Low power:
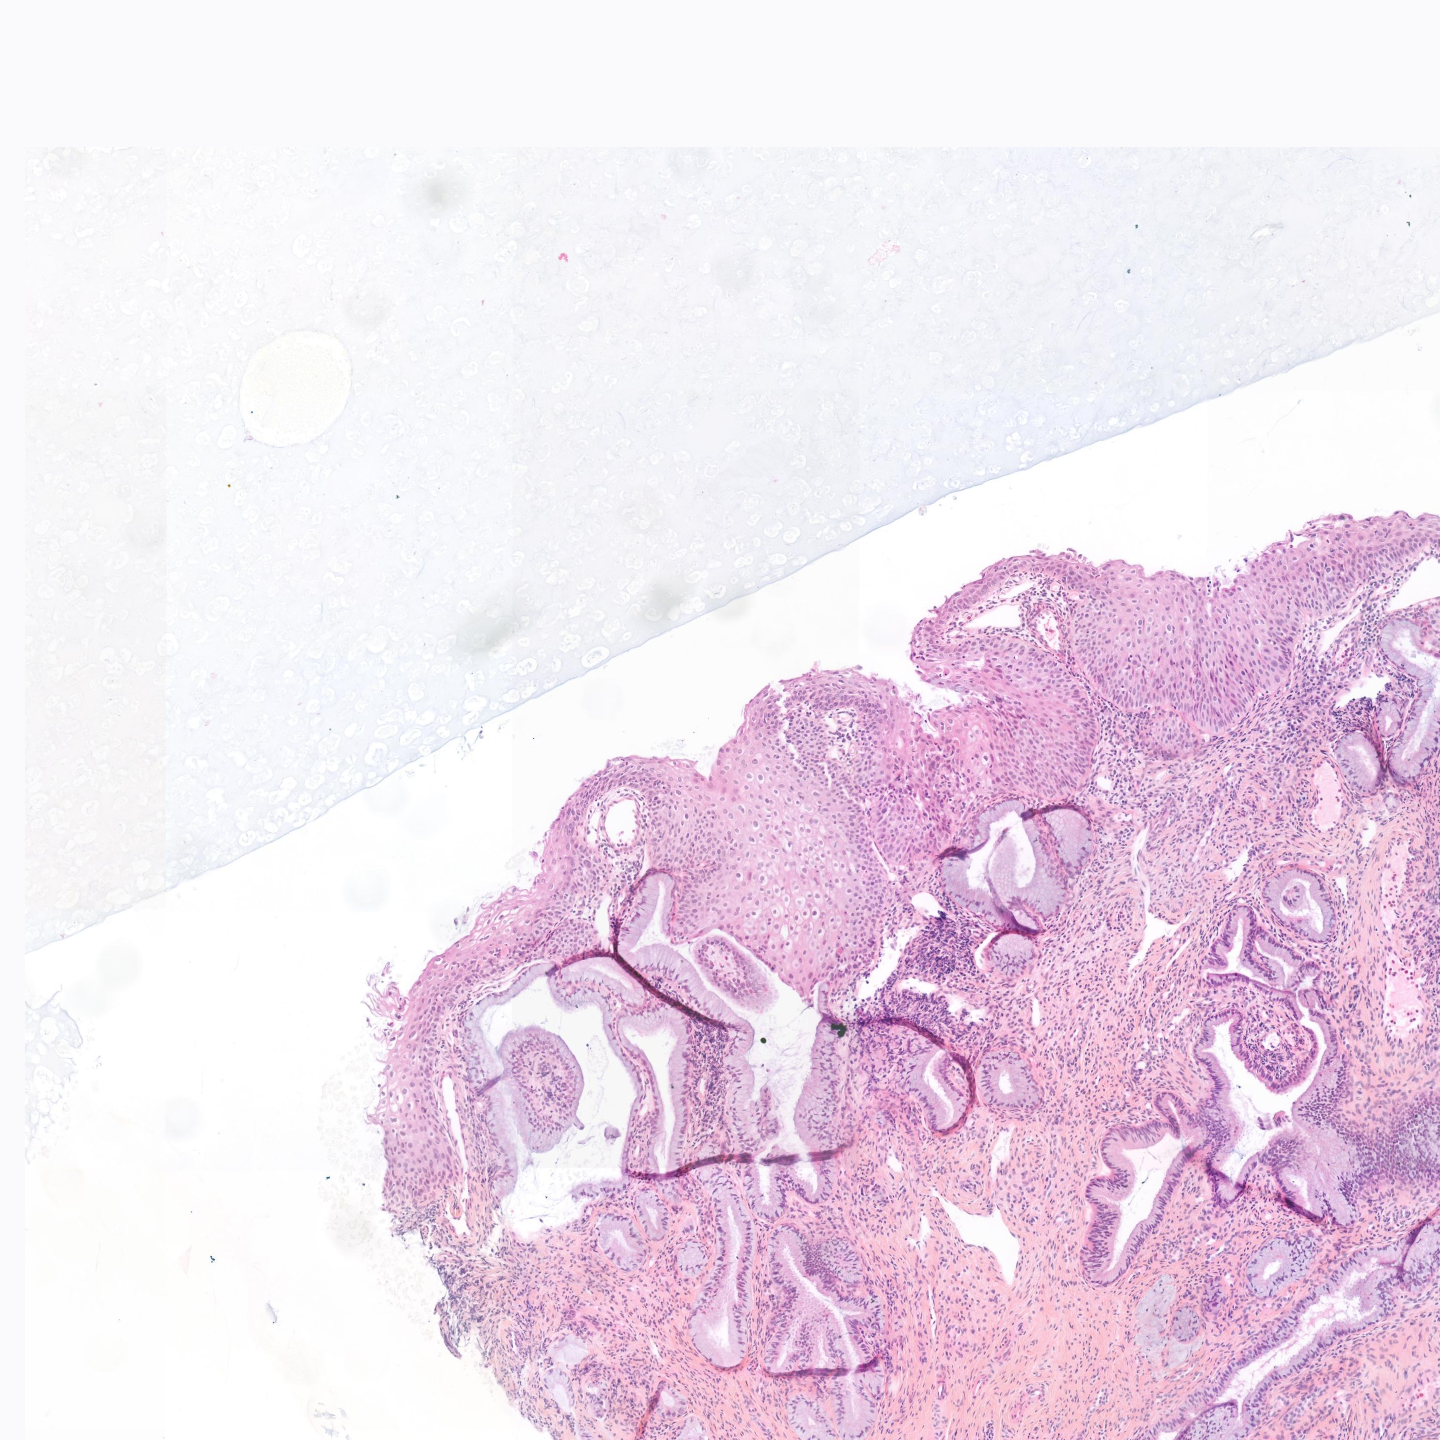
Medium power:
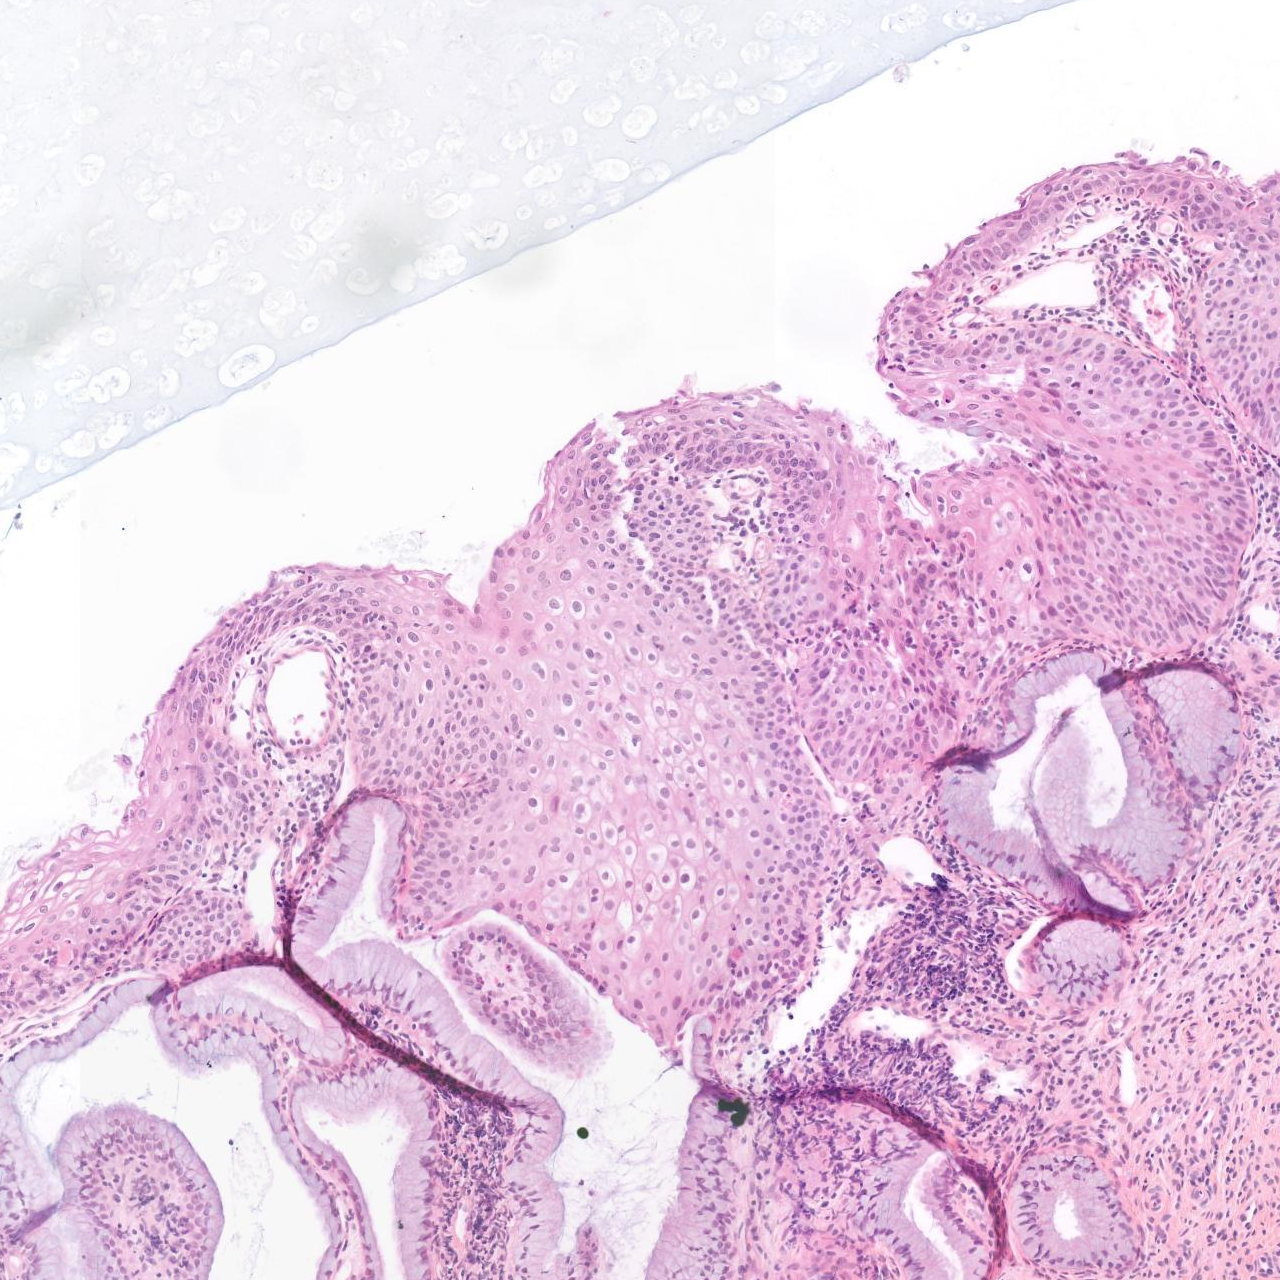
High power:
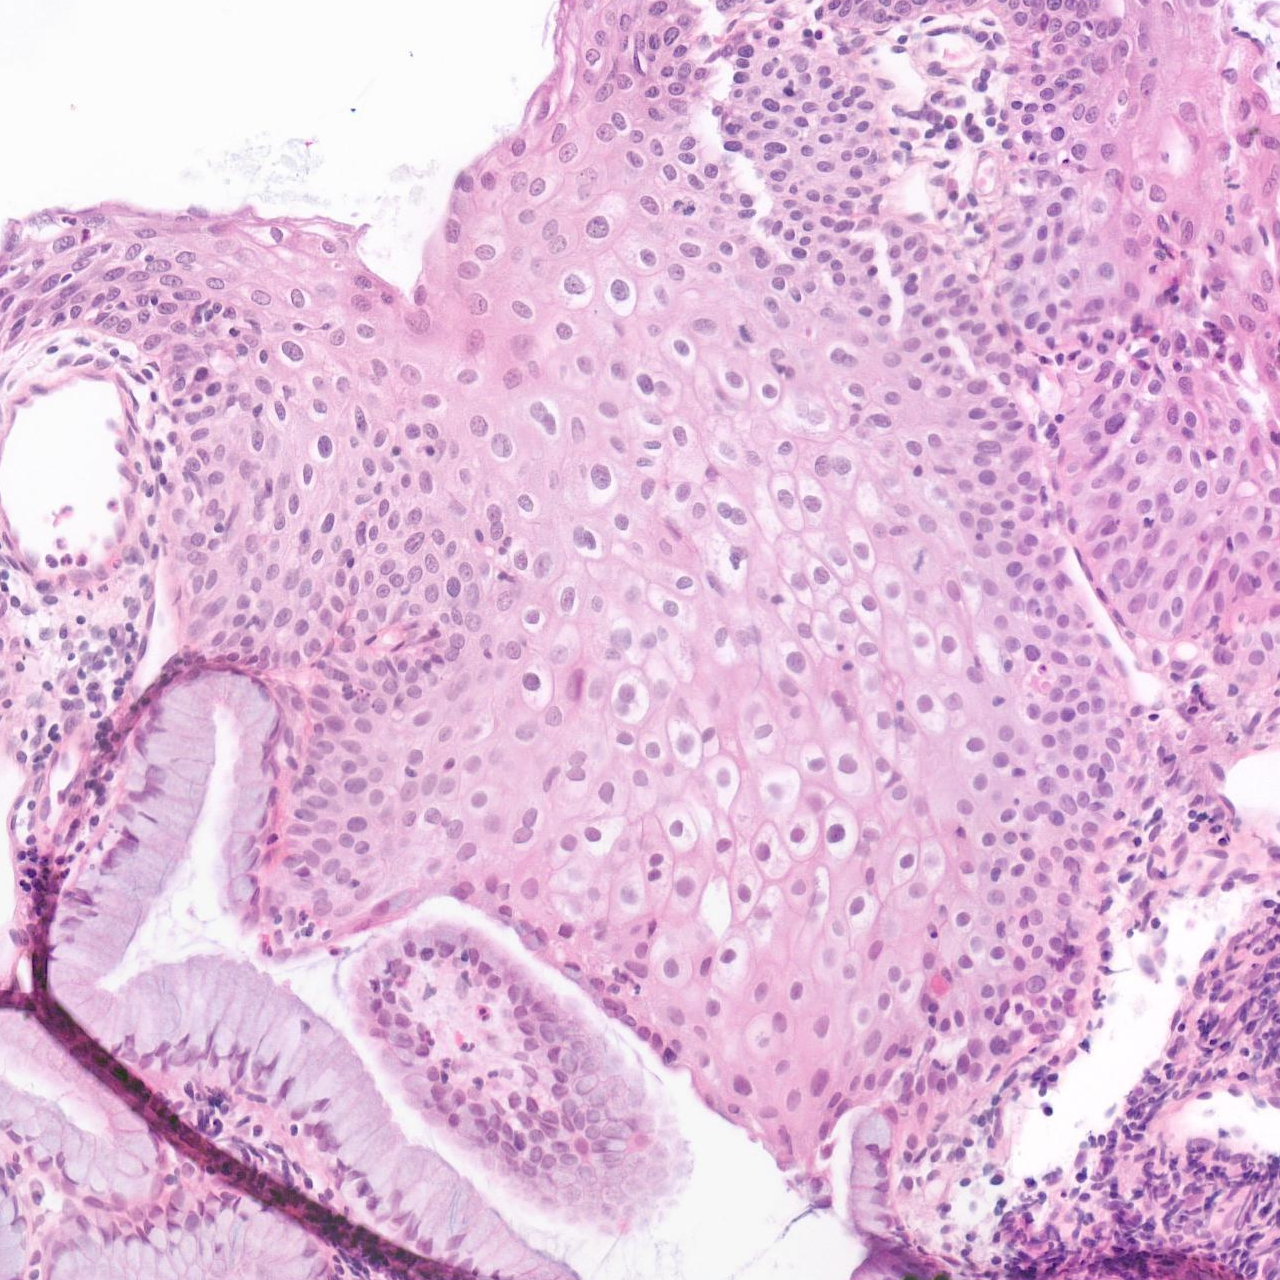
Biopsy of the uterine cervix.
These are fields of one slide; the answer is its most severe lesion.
Slide grade: LSIL (low-grade squamous intraepithelial lesion).